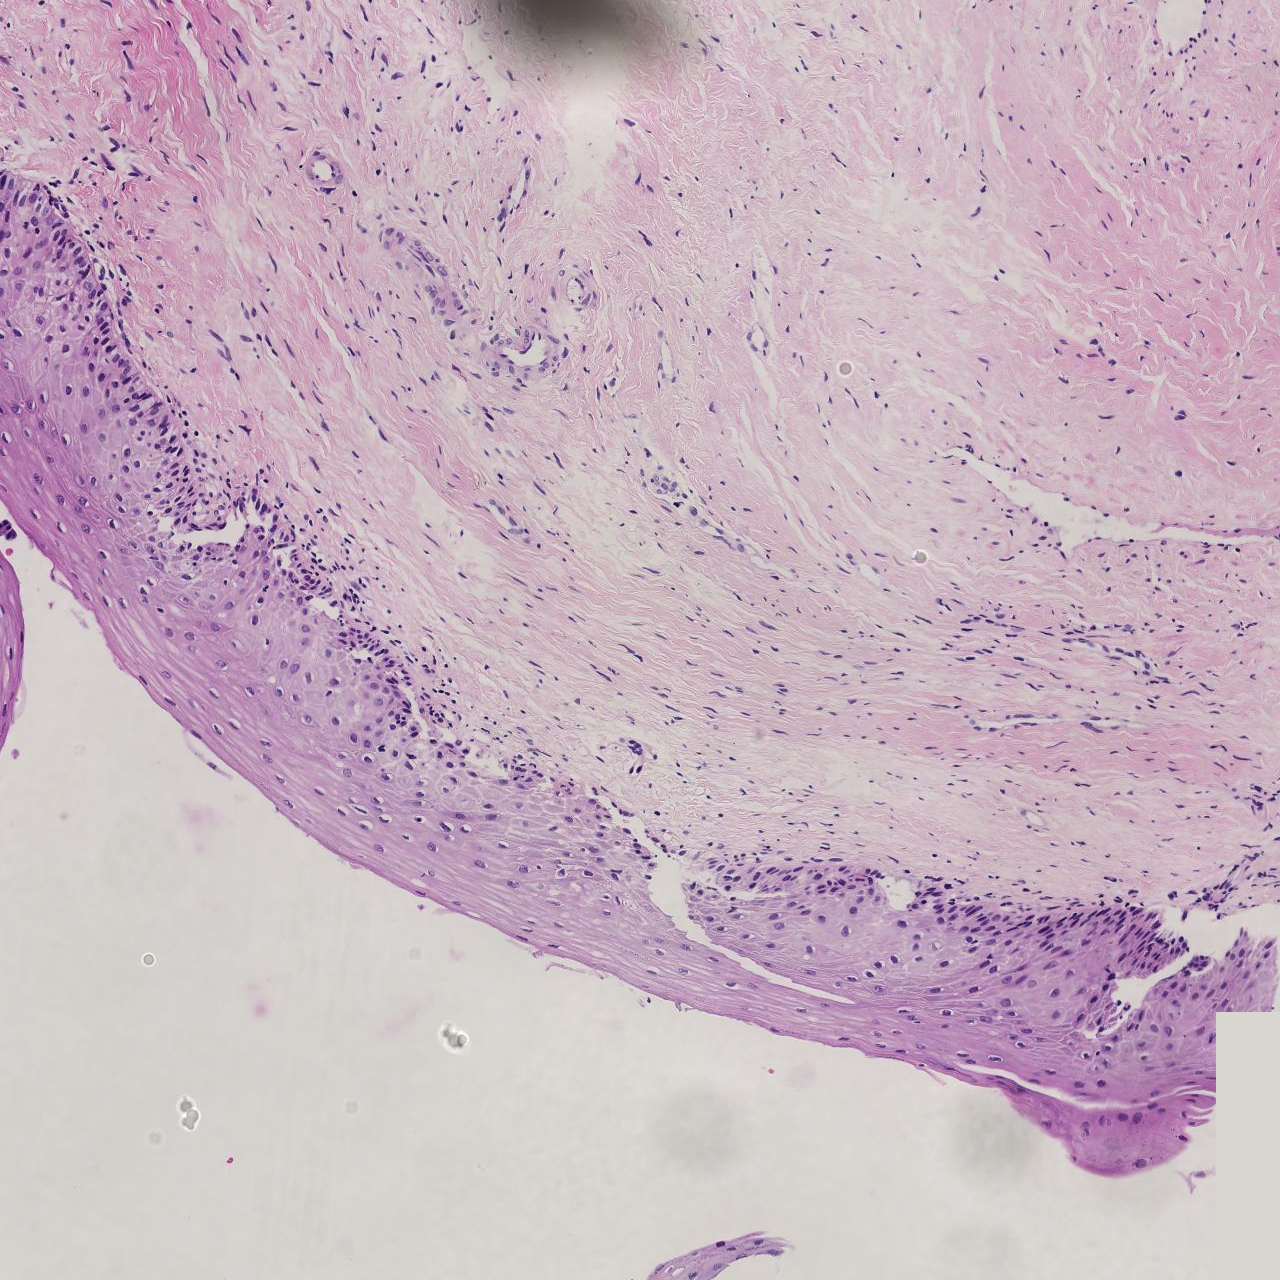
Cervical biopsy.
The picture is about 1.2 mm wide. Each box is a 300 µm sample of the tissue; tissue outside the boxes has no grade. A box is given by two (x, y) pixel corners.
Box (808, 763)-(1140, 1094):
Benign (normal or subnormal).
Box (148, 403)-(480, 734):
Benign (normal or subnormal).